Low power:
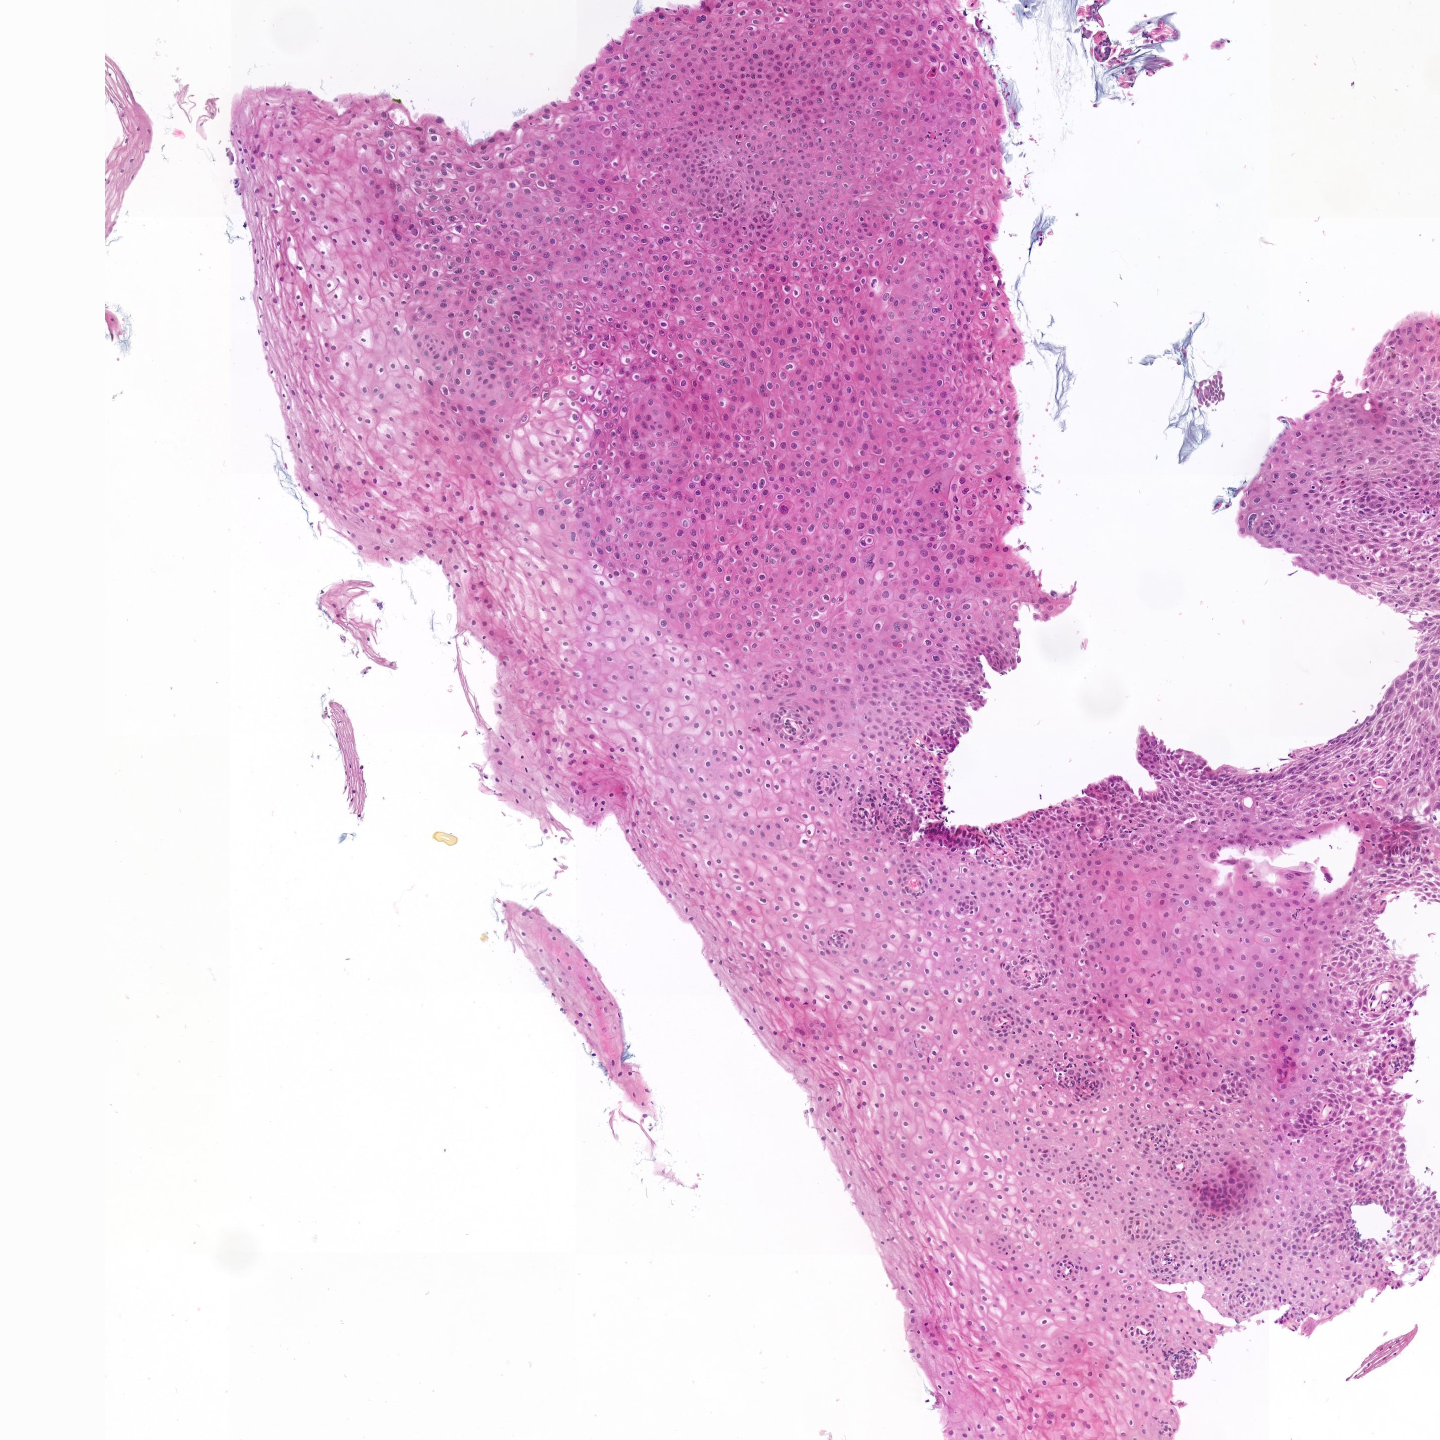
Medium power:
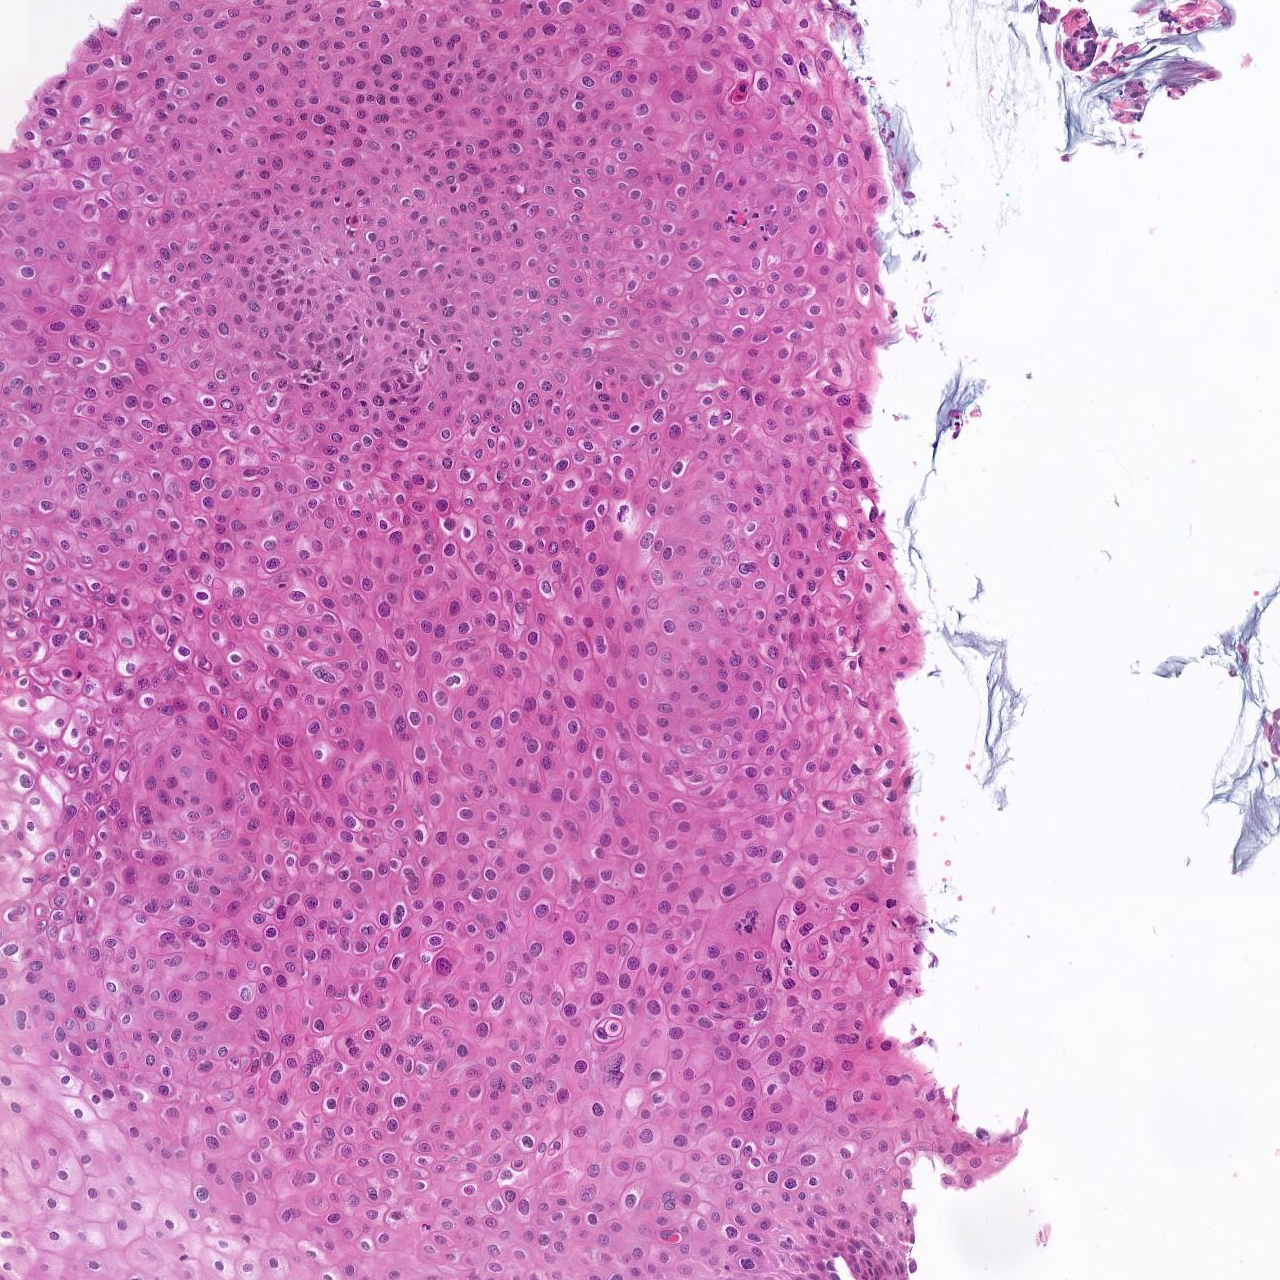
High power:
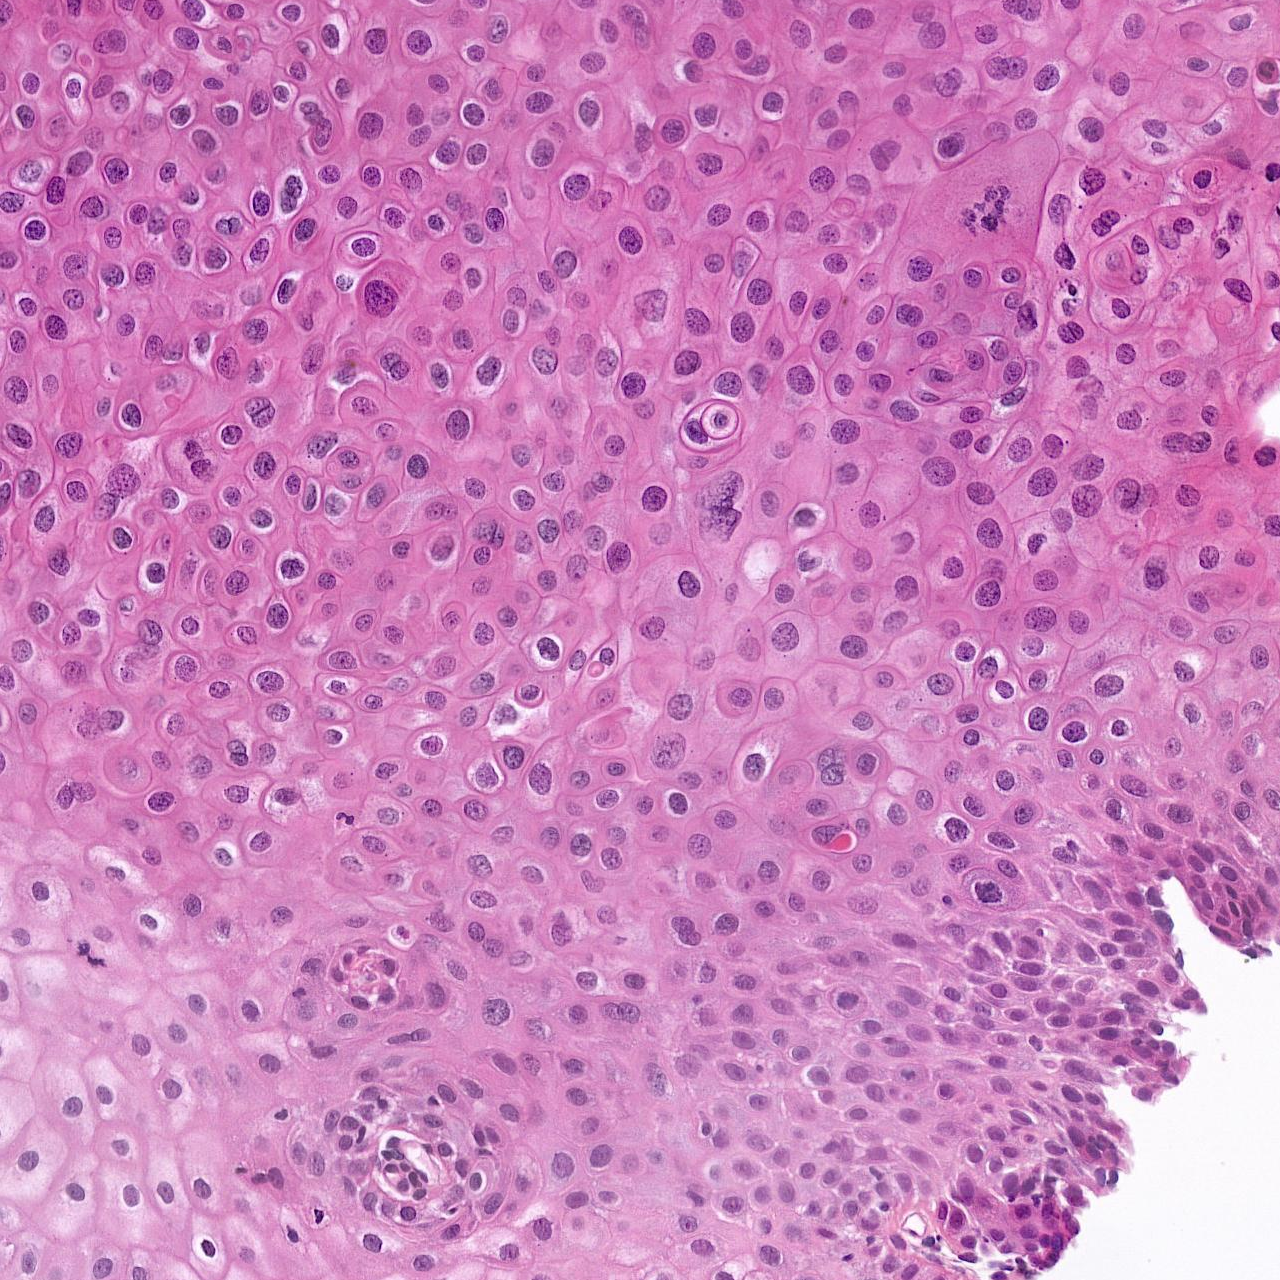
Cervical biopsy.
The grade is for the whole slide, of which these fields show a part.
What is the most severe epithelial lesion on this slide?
Most severe finding on the slide: low-grade squamous intraepithelial lesion.